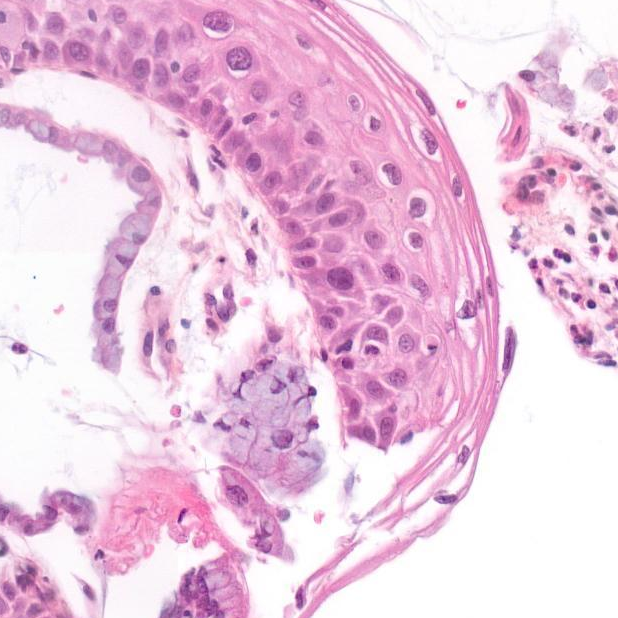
Cervical biopsy.
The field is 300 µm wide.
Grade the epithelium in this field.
Low-grade squamous intraepithelial lesion.